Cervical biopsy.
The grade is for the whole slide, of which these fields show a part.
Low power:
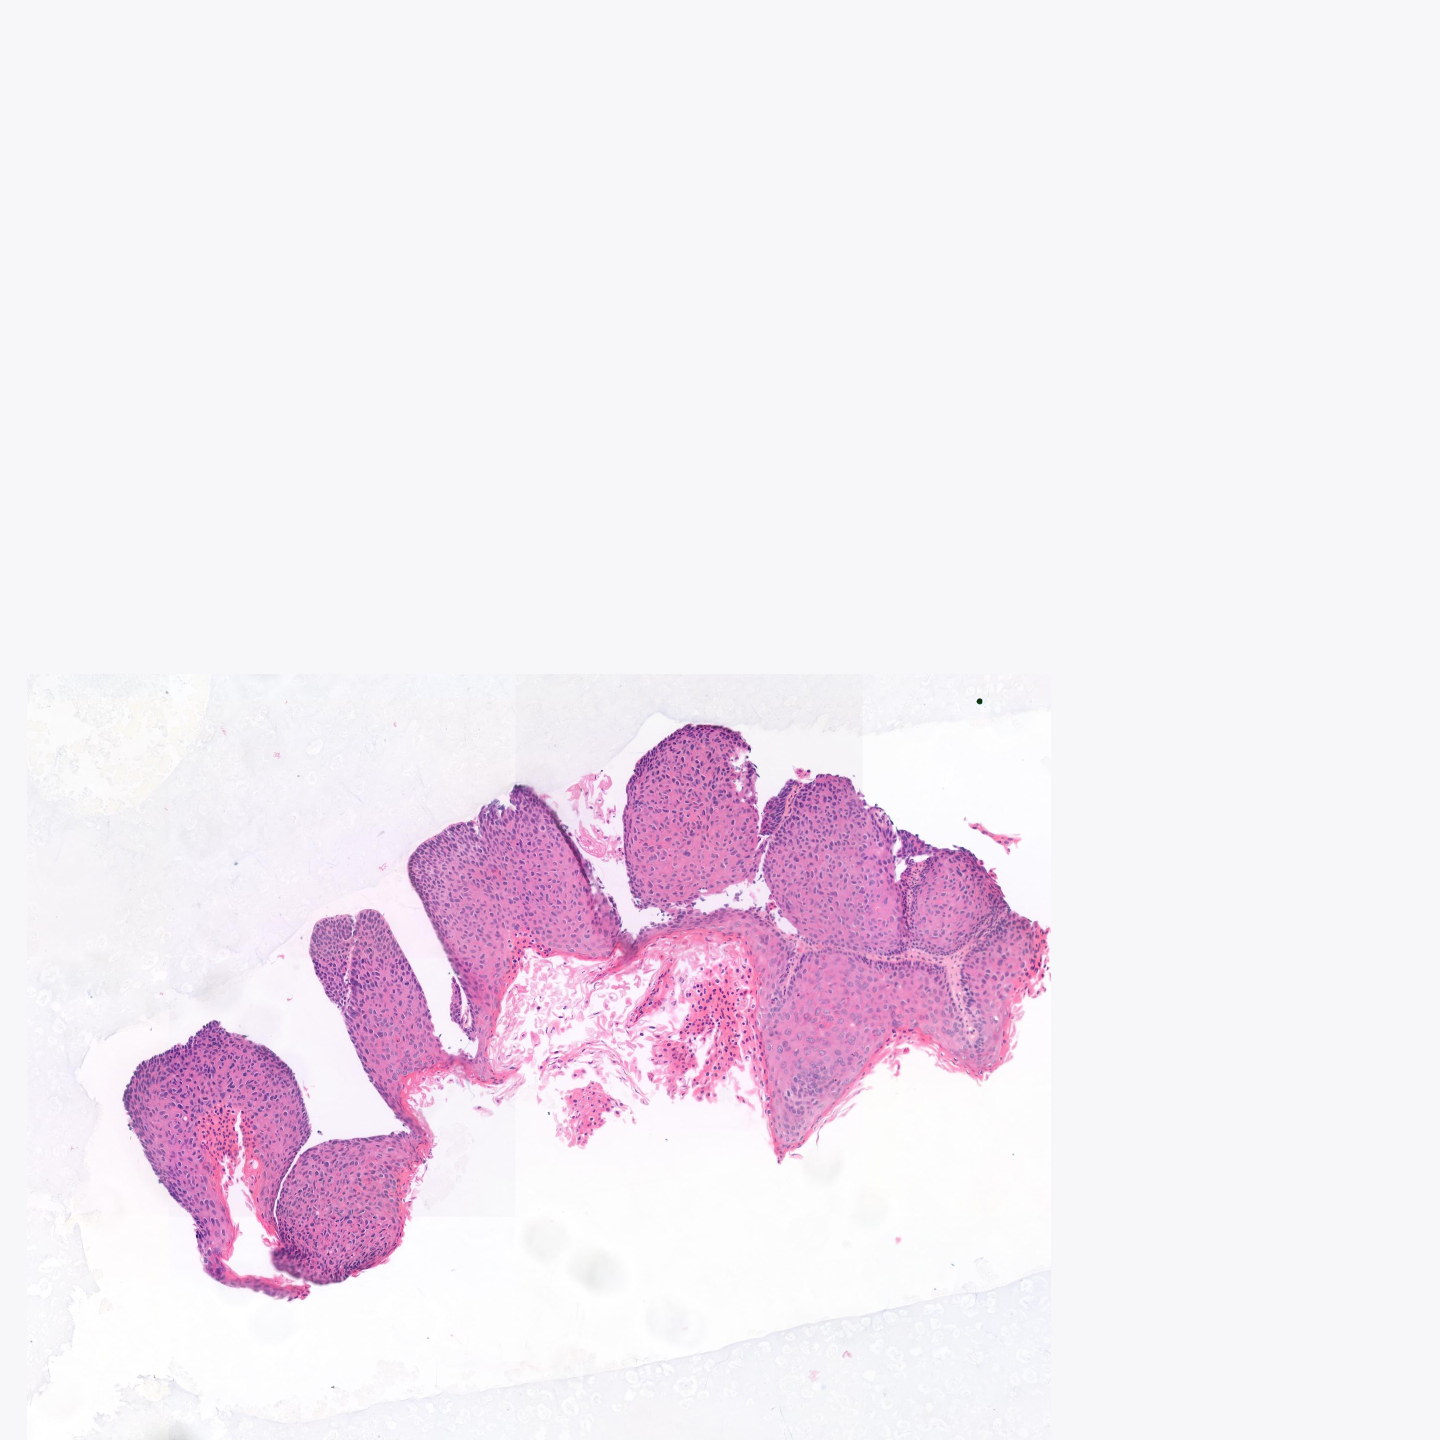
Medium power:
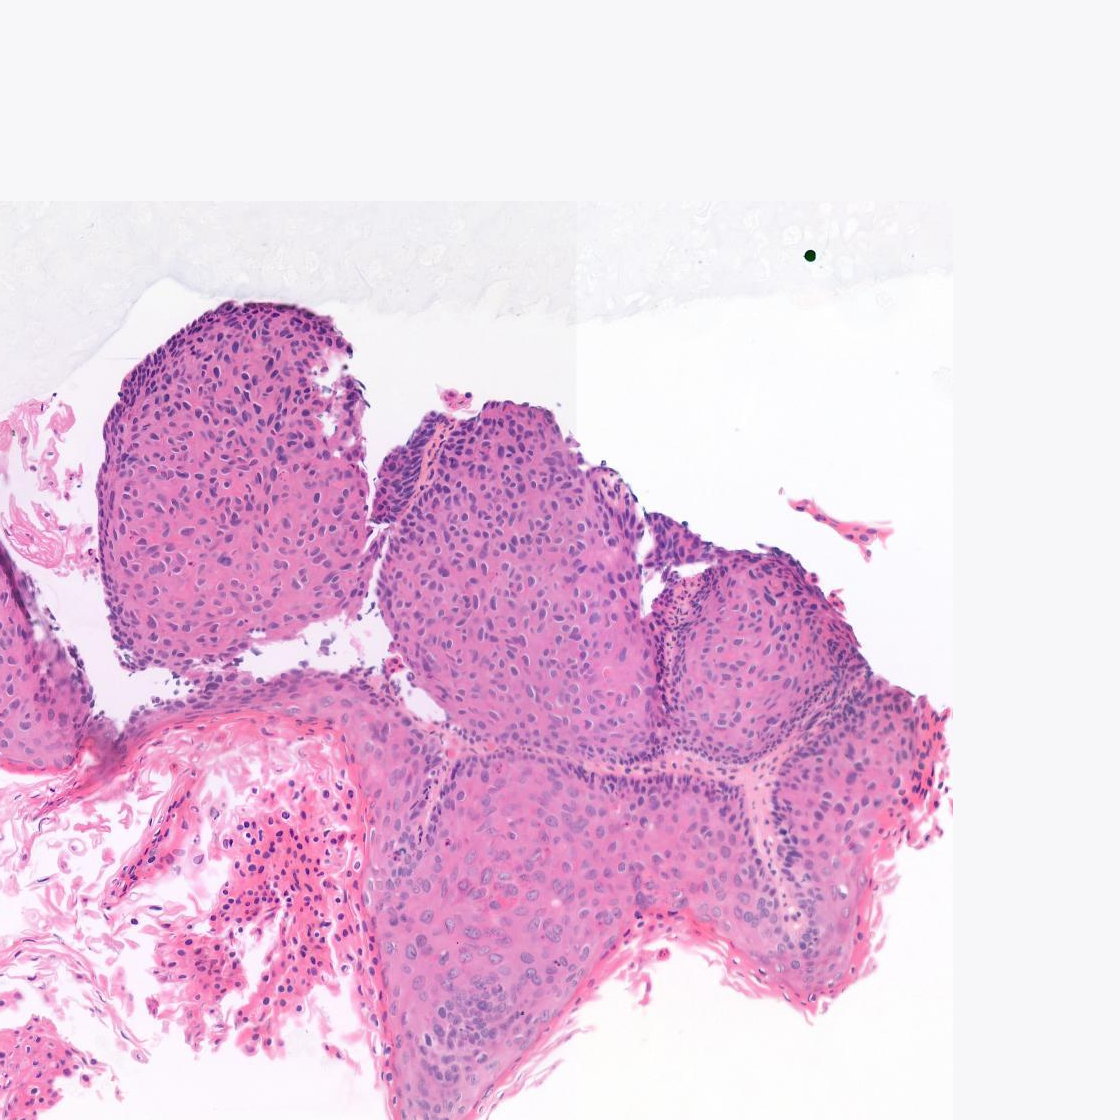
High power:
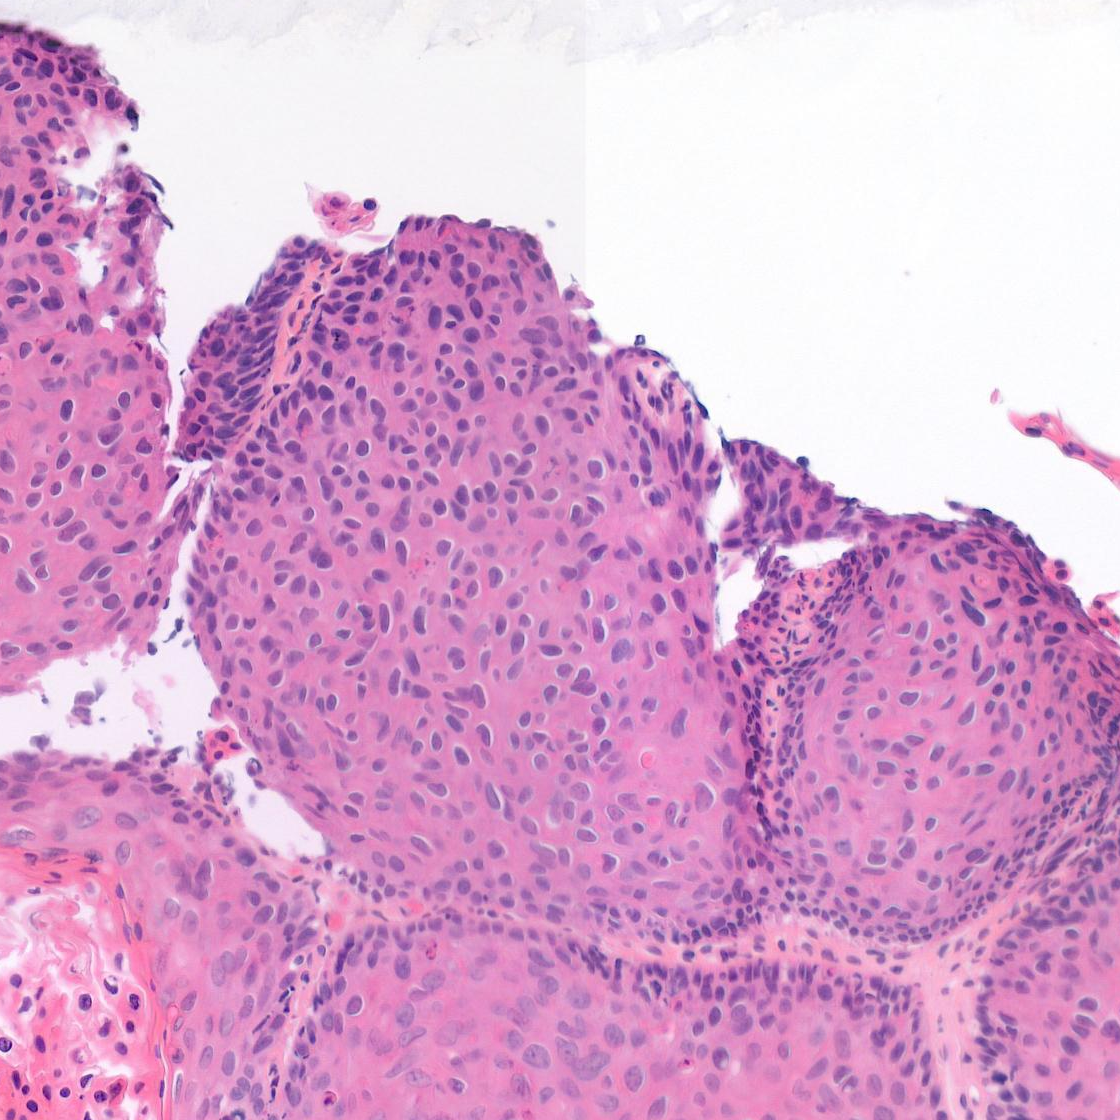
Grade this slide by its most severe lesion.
Most severe finding on the slide: LSIL (low-grade squamous intraepithelial lesion).